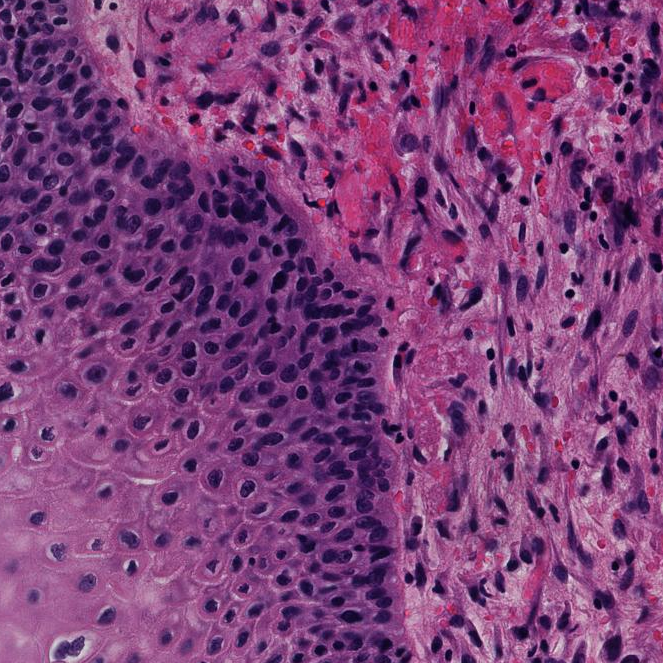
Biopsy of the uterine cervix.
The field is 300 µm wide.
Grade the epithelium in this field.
Low-grade squamous intraepithelial lesion.